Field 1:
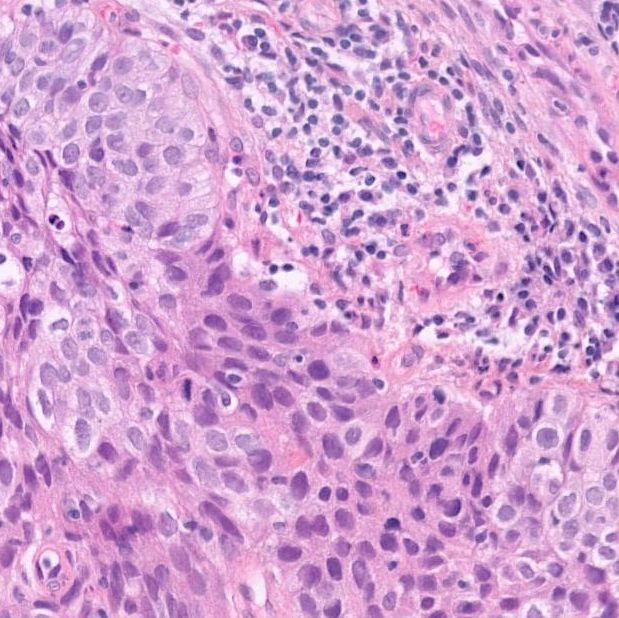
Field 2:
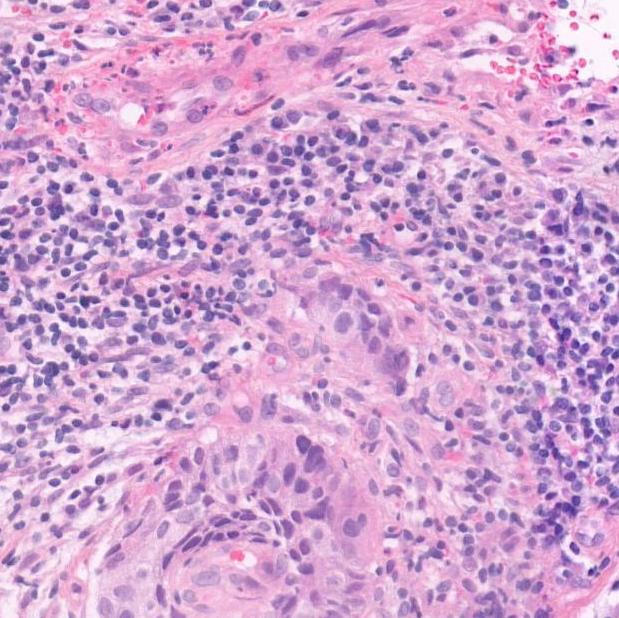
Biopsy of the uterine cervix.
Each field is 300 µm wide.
Field 1: invasive squamous carcinoma.
Field 2: invasive squamous carcinoma.